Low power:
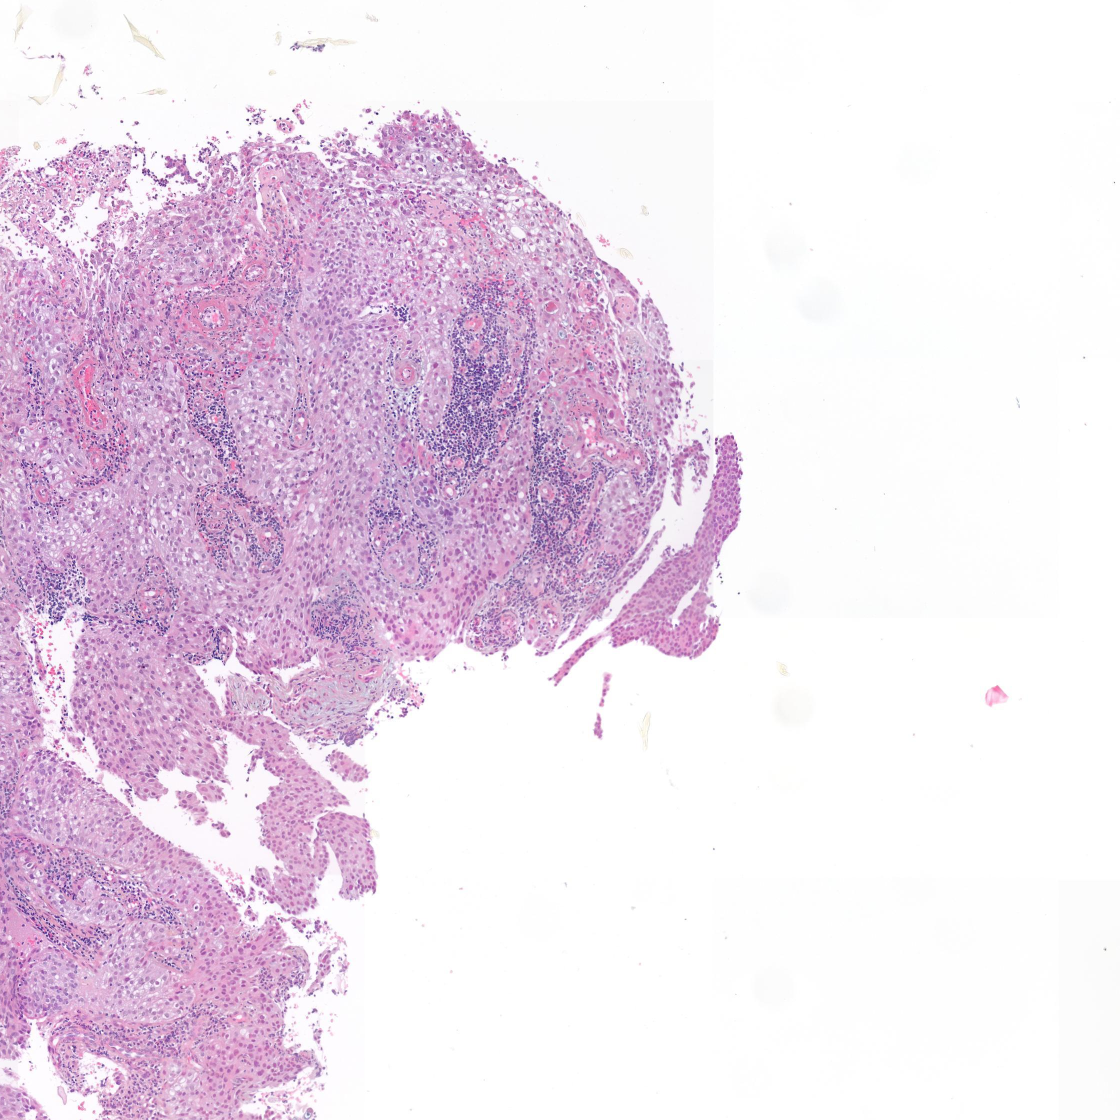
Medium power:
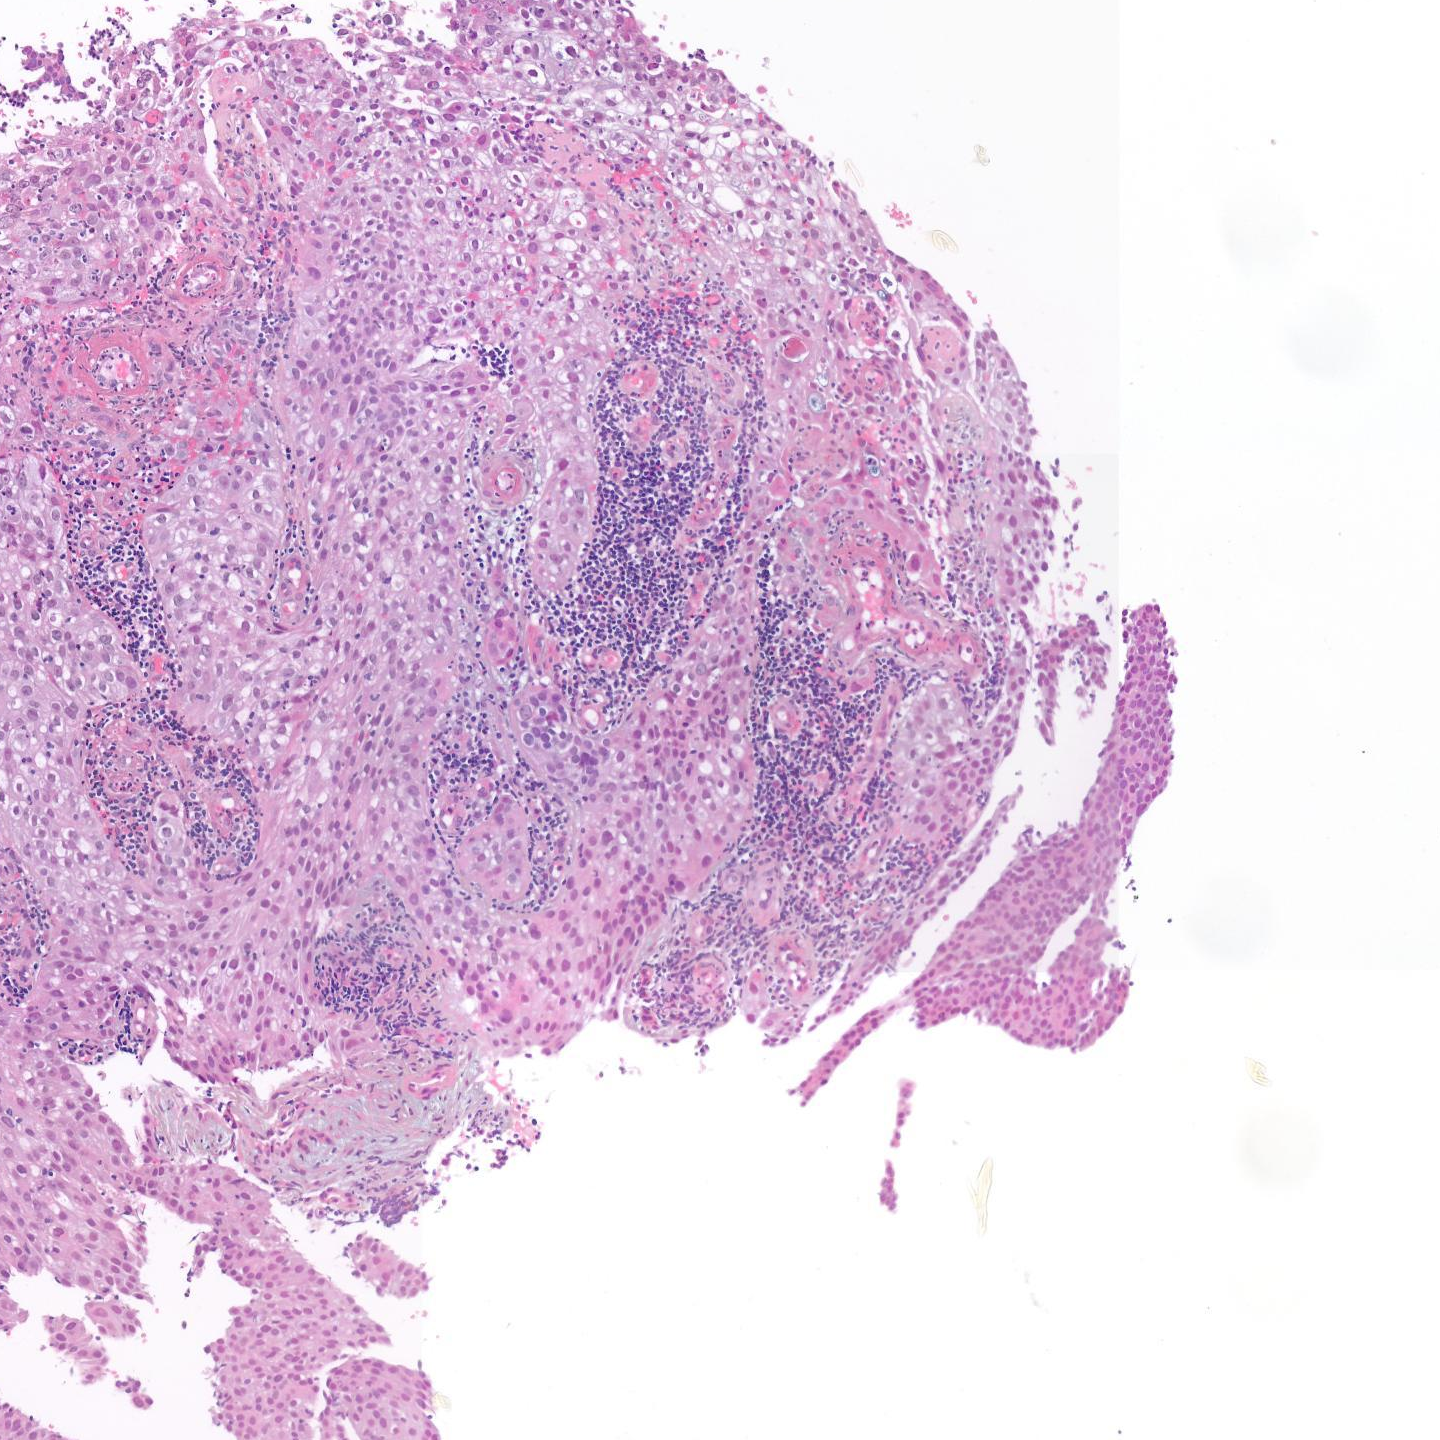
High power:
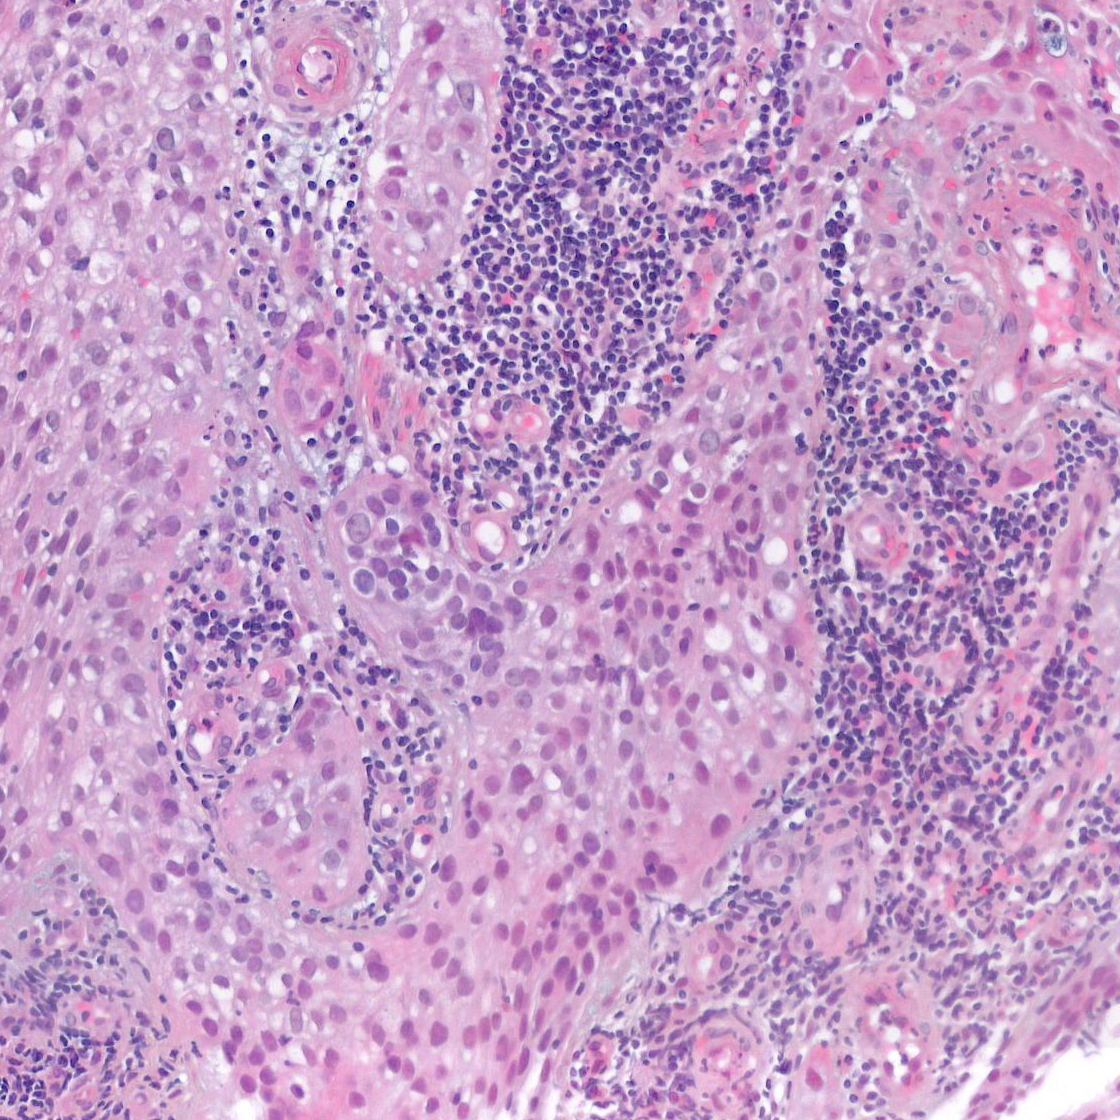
Biopsy of the uterine cervix.
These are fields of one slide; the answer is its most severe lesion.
Most severe finding on the slide: invasive squamous carcinoma.